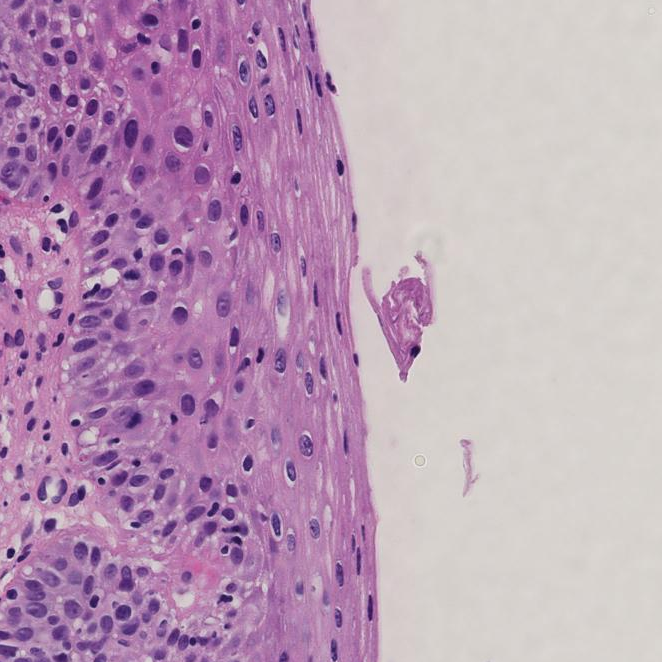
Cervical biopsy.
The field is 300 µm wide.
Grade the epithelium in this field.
Benign.